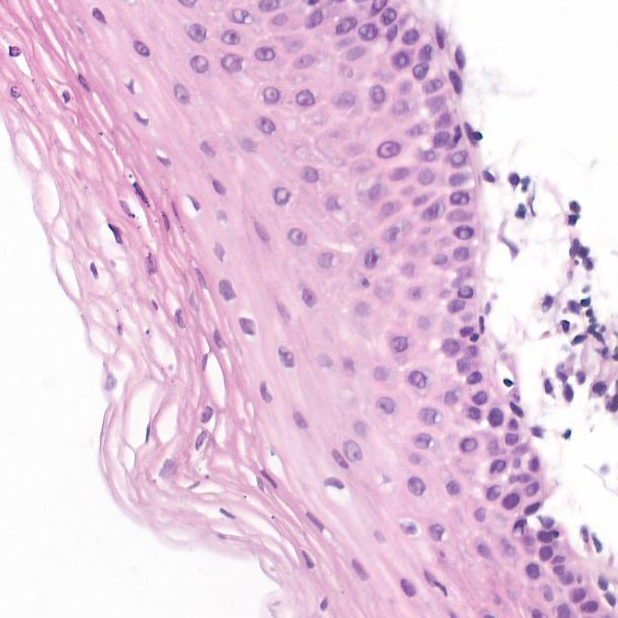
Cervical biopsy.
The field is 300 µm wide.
Benign.